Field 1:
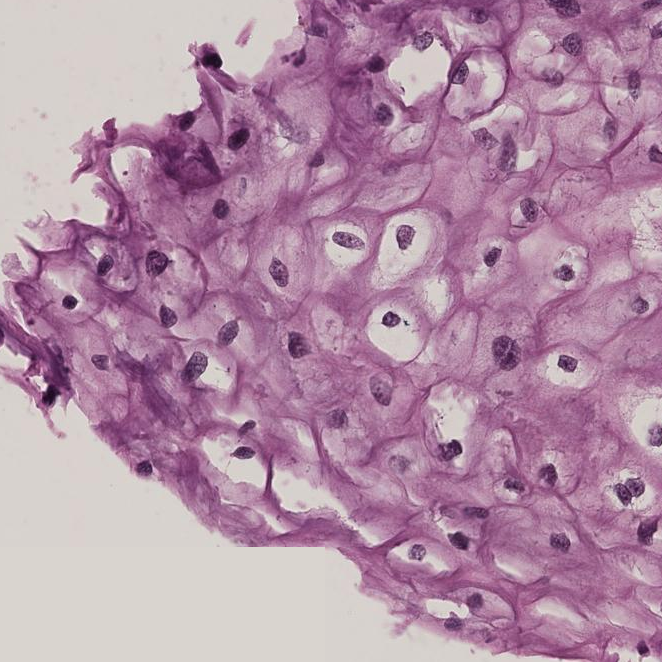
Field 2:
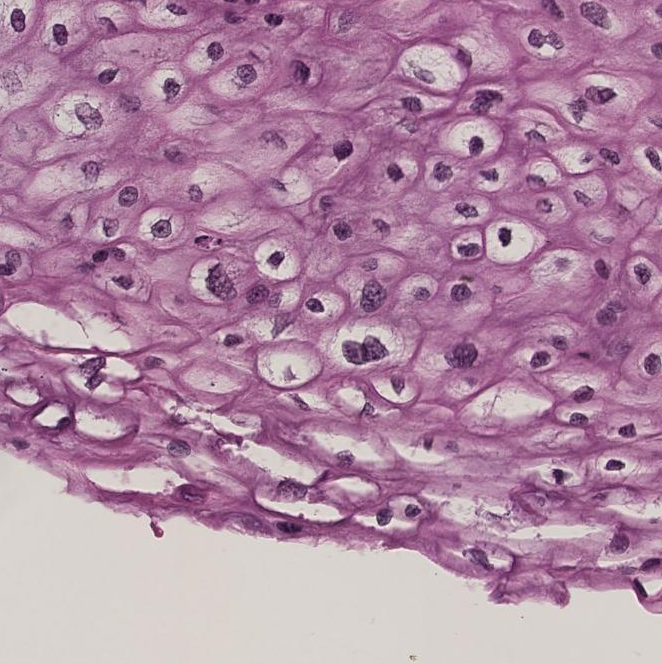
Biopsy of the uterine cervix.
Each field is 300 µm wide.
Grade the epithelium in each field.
Field 1: LSIL (low-grade squamous intraepithelial lesion).
Field 2: LSIL (low-grade squamous intraepithelial lesion).